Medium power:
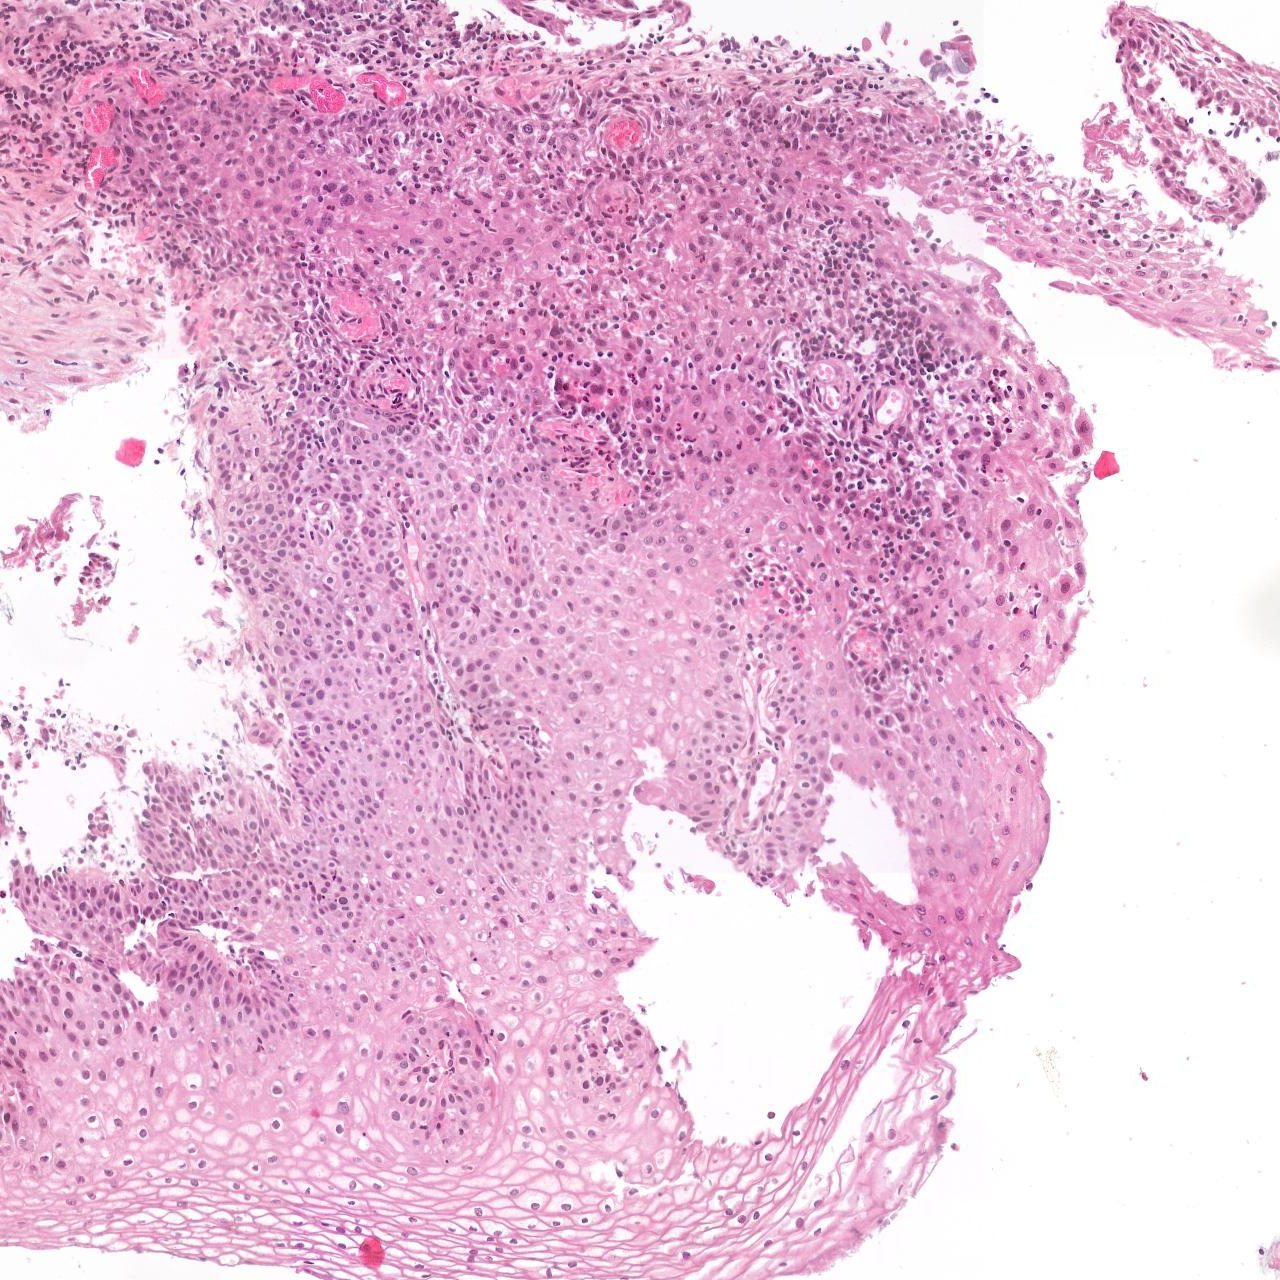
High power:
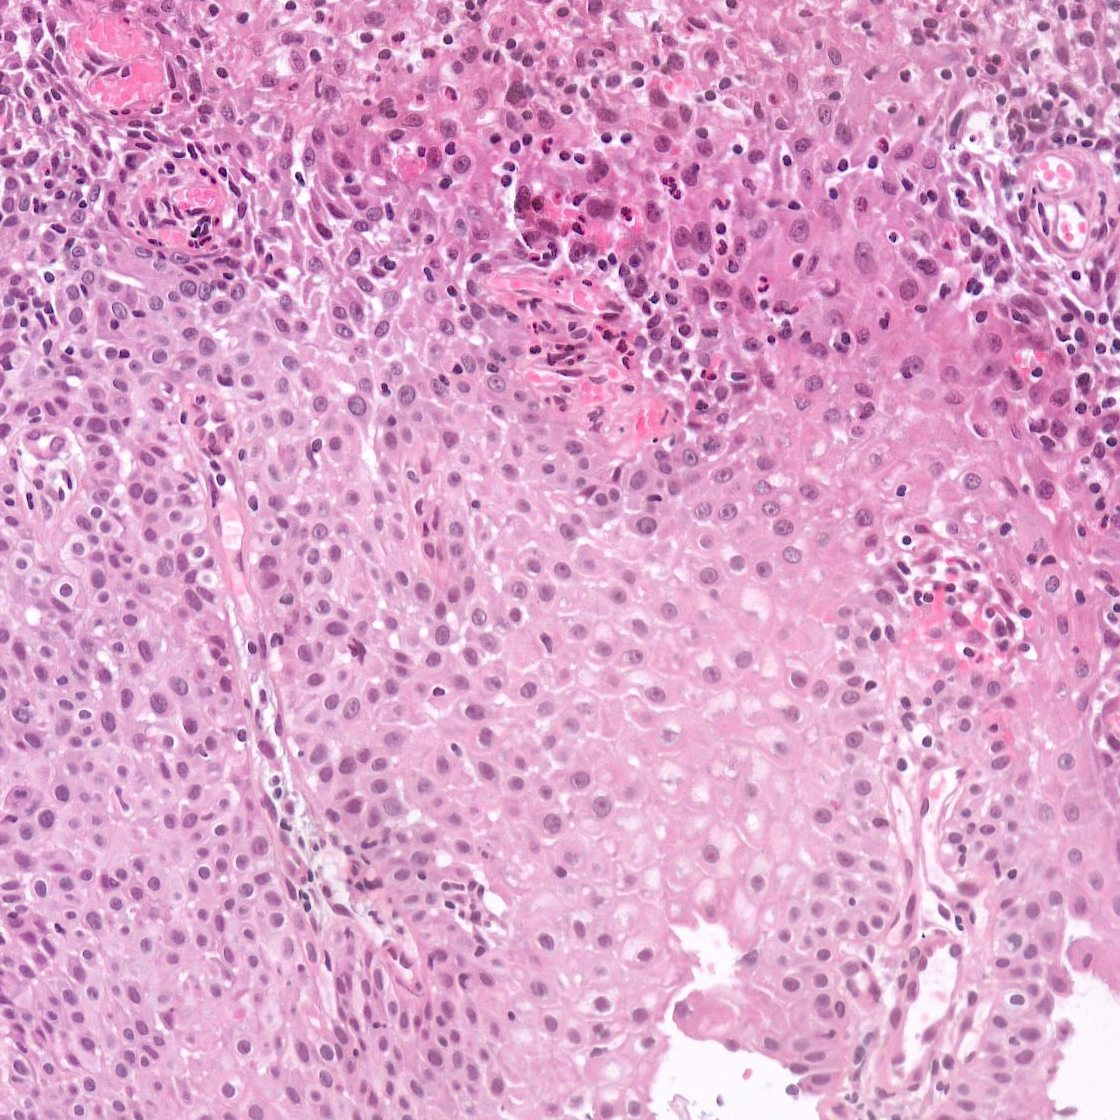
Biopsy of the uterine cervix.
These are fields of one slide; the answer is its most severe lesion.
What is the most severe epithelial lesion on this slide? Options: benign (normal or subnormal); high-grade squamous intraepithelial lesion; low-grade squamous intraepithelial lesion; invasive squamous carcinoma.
Benign (normal or subnormal).